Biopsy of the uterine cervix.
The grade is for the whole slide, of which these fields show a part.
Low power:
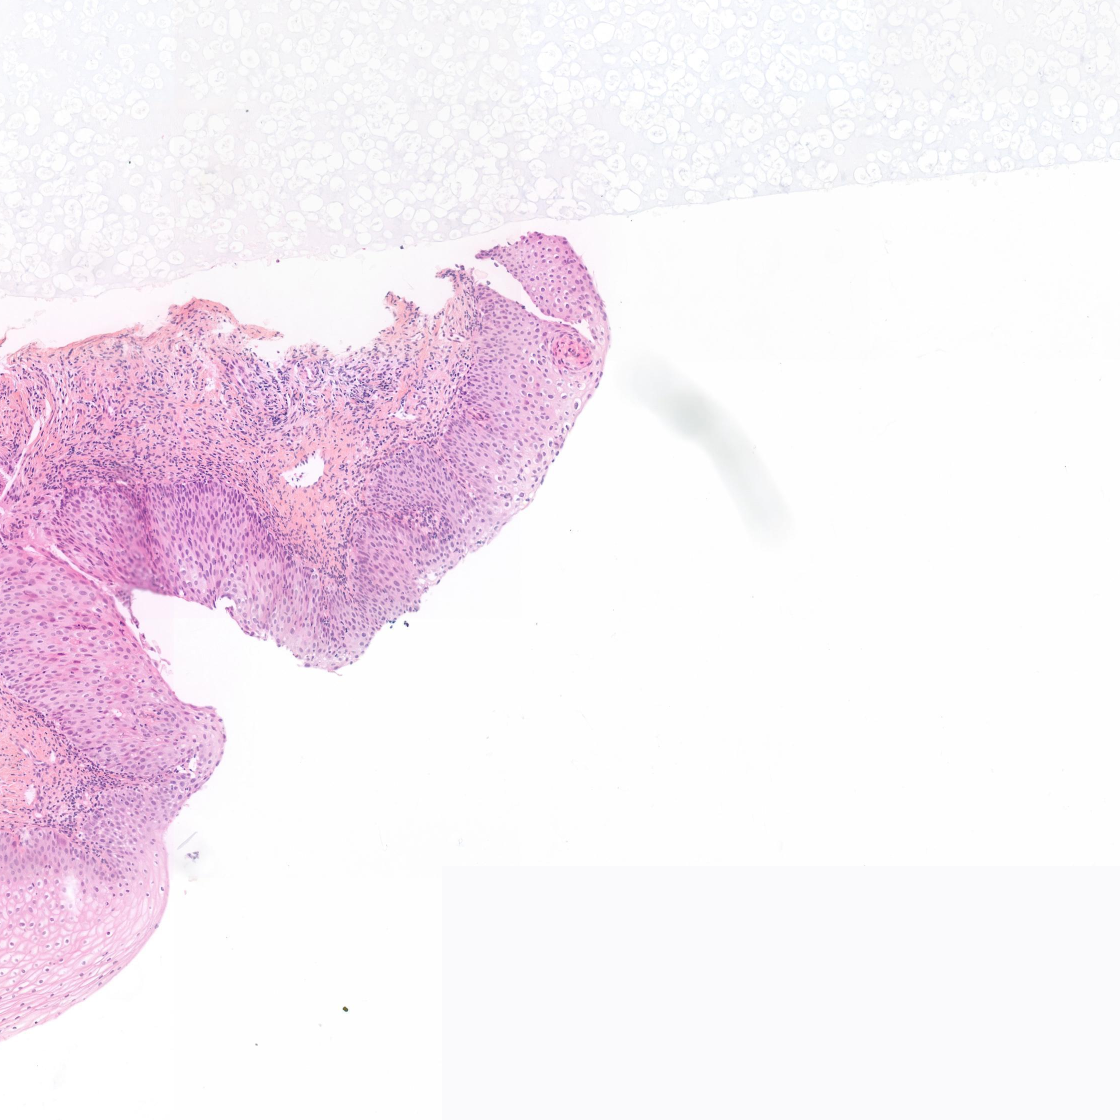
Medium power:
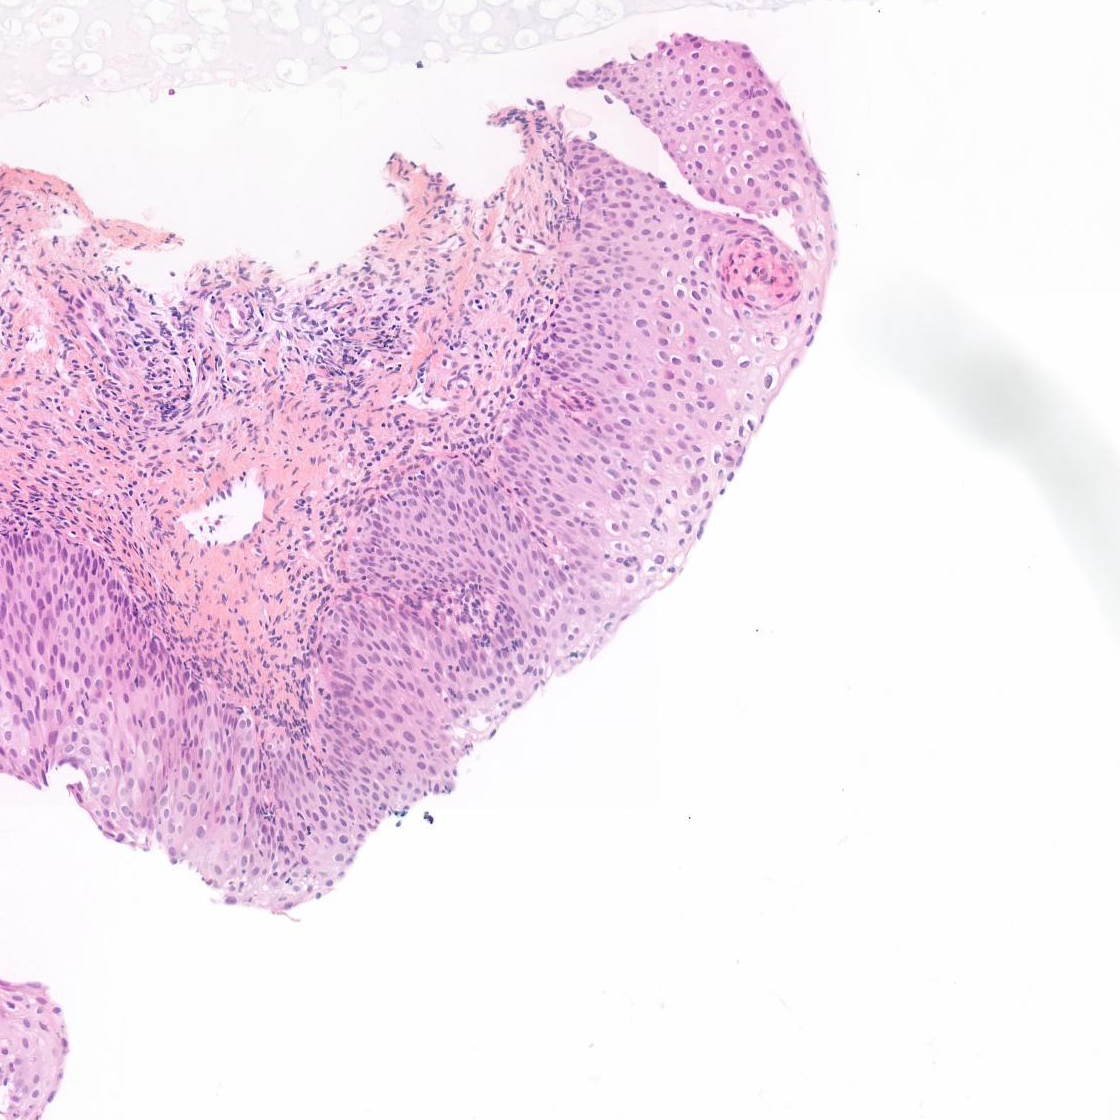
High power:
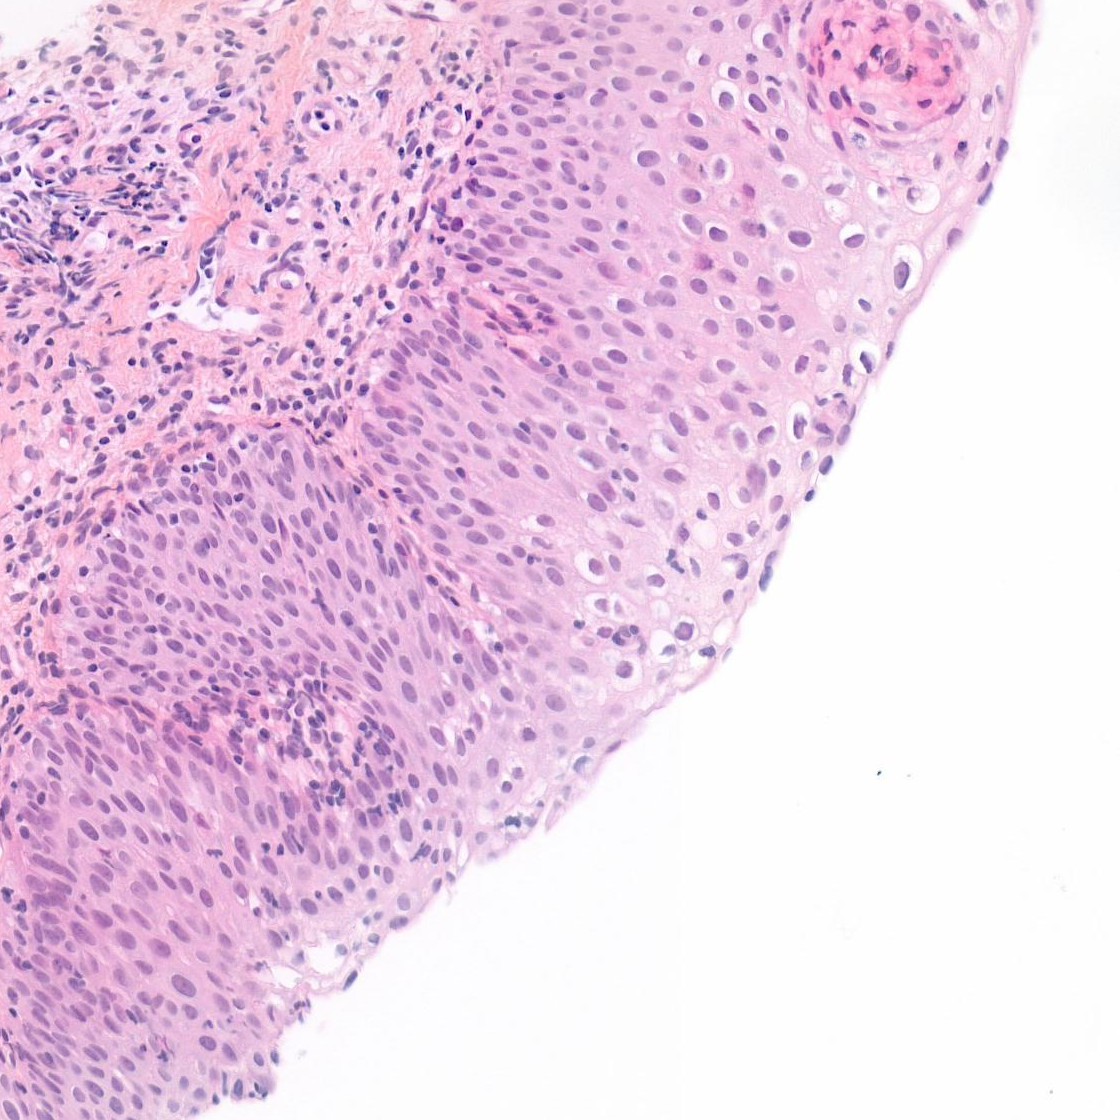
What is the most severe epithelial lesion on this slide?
Most severe finding on the slide: high-grade squamous intraepithelial lesion.